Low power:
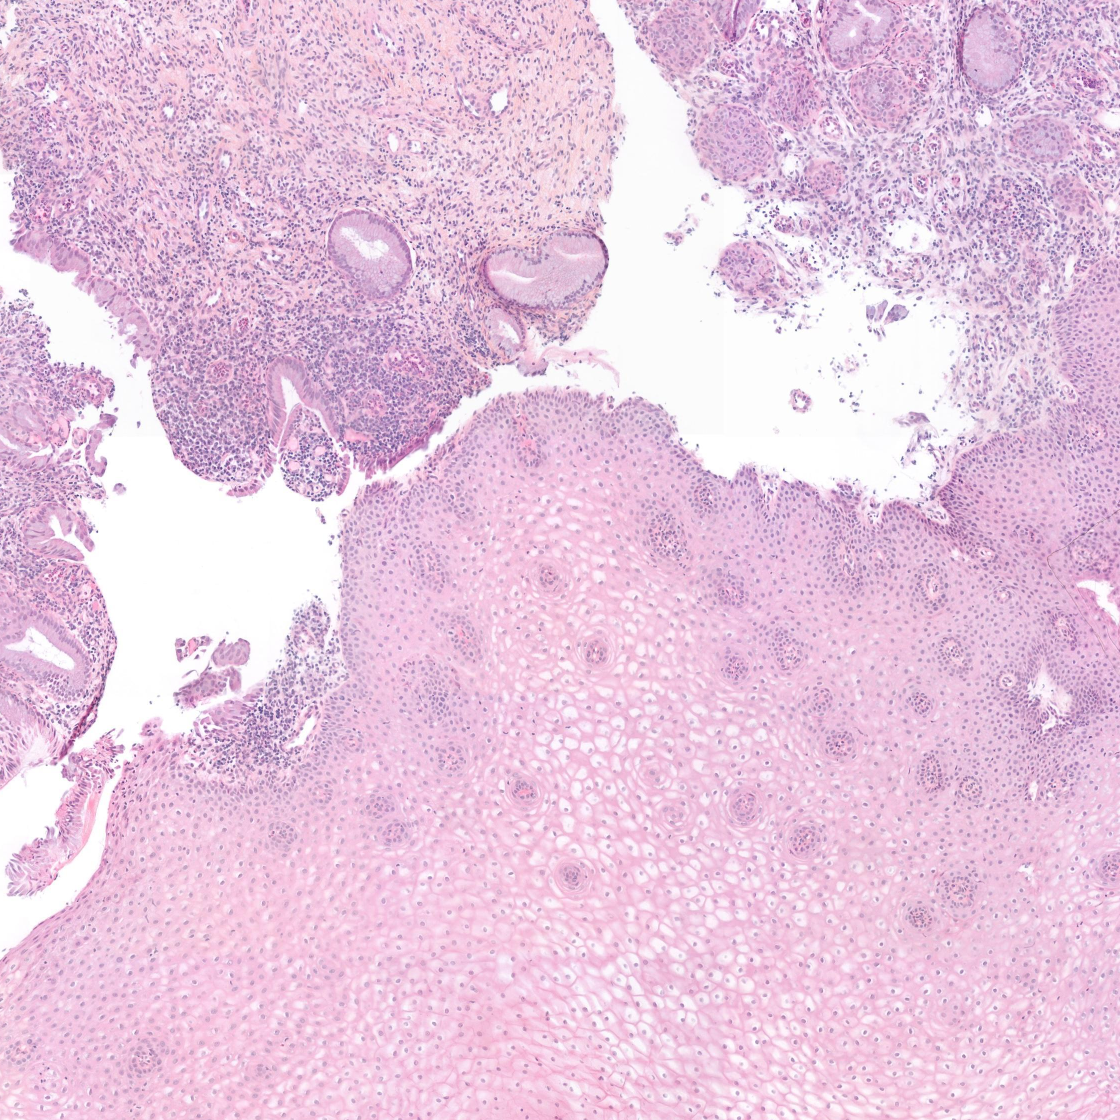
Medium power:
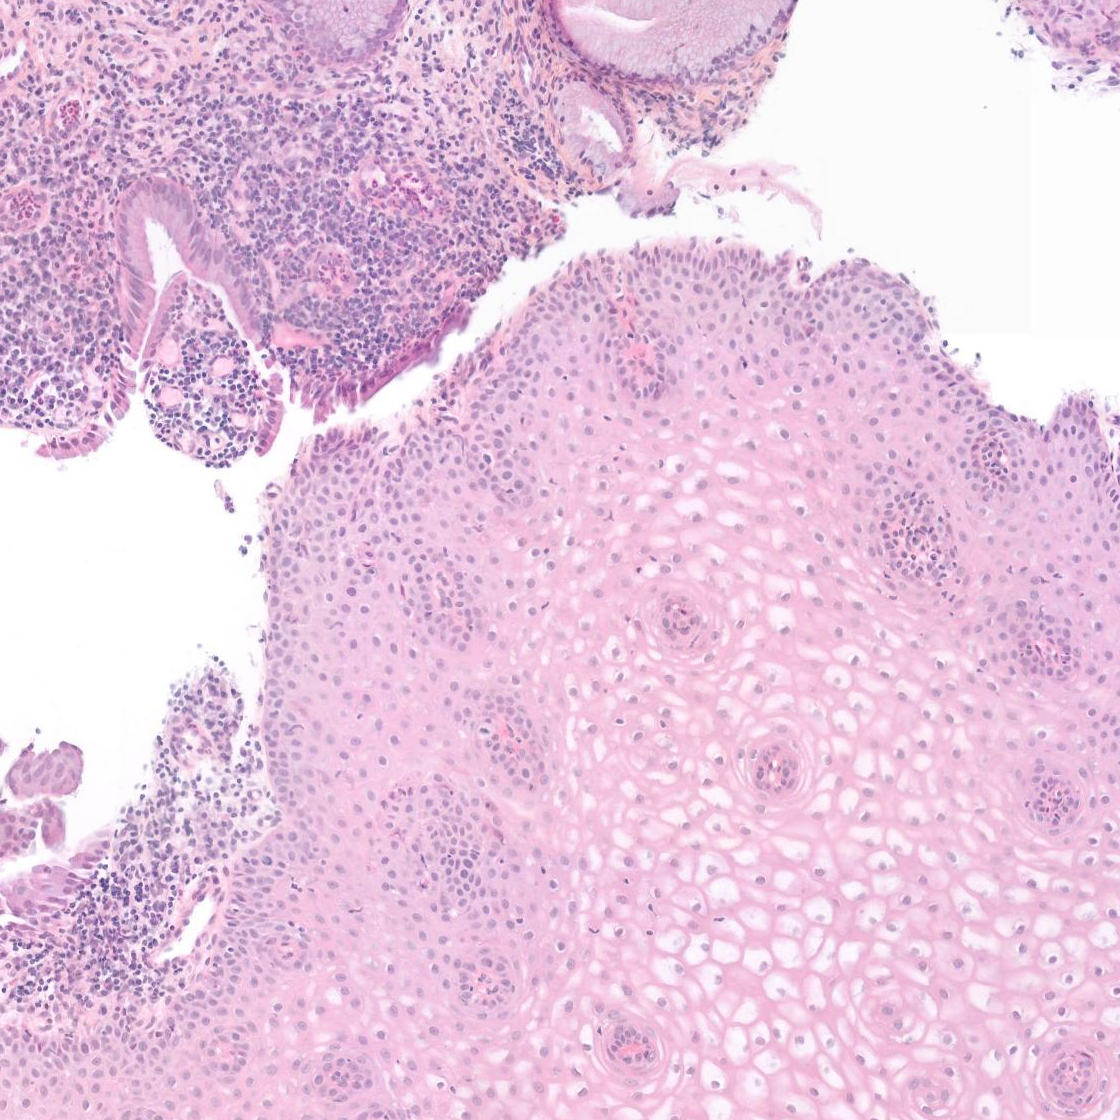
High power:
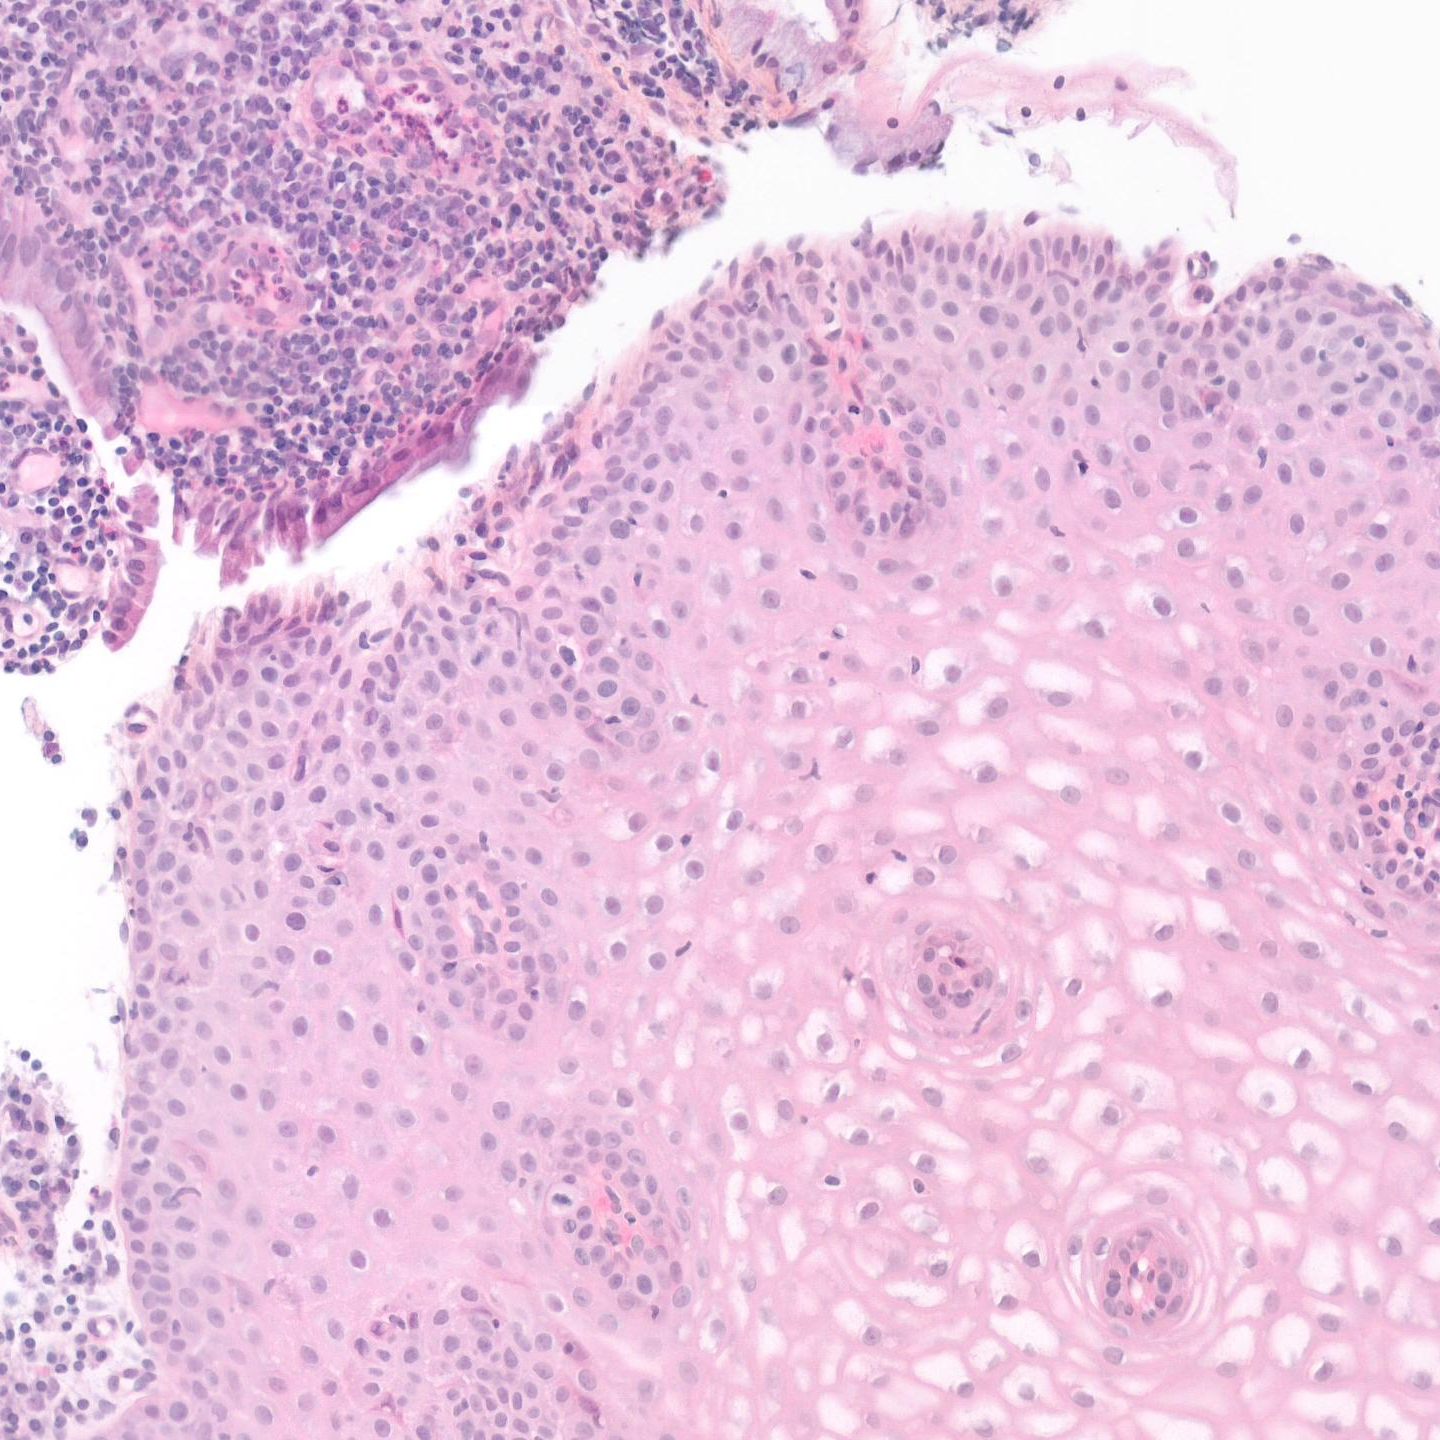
Biopsy of the uterine cervix.
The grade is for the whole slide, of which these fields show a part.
Slide grade: benign (normal or subnormal).